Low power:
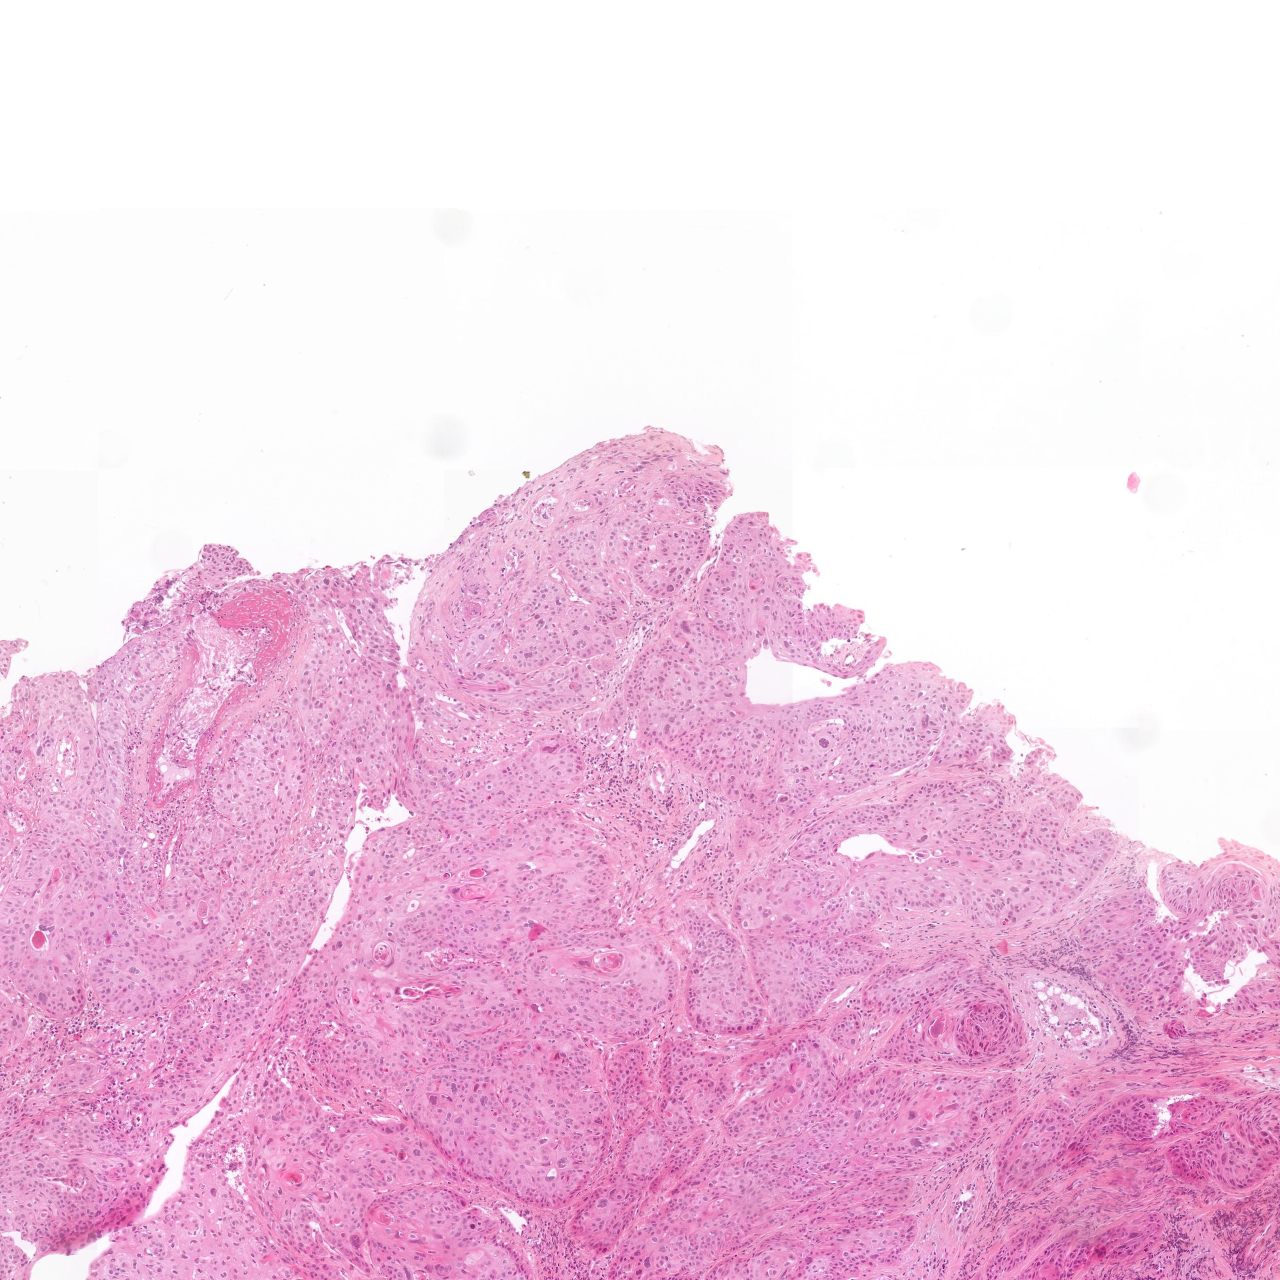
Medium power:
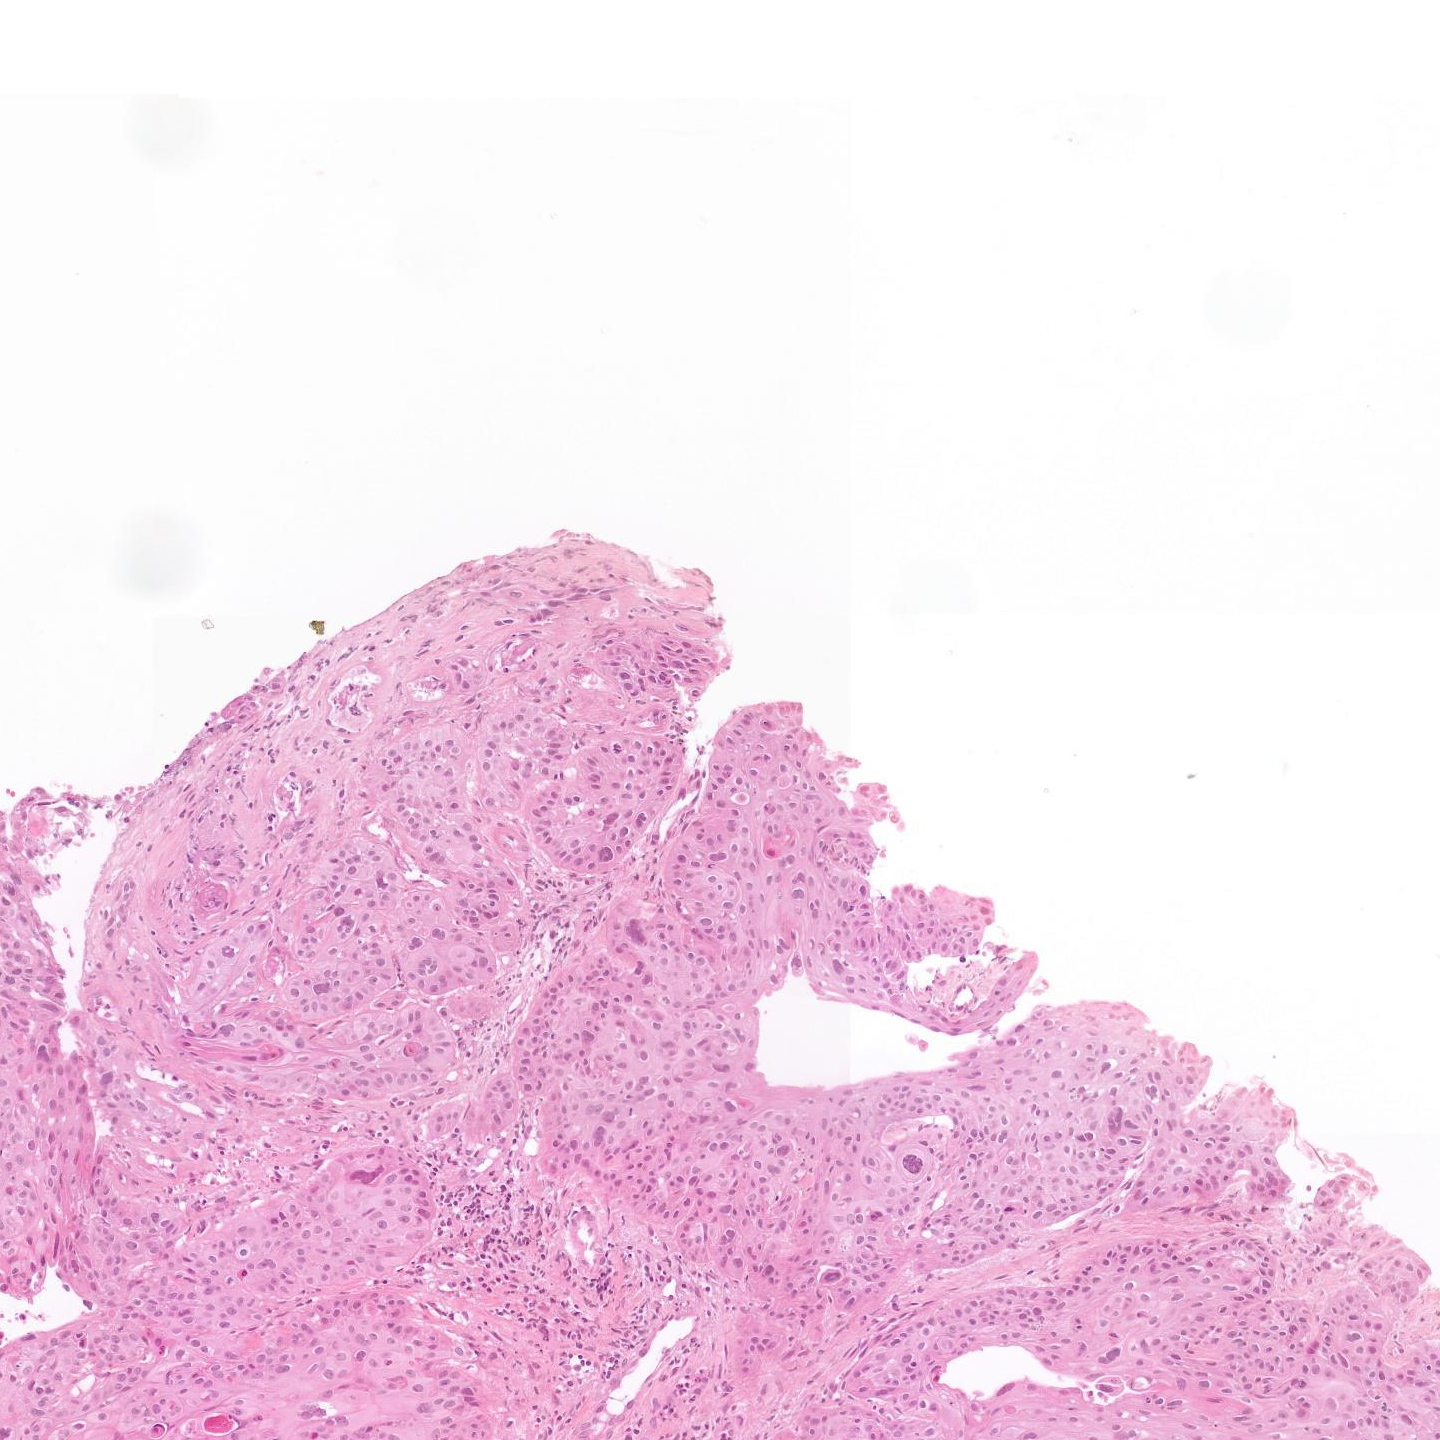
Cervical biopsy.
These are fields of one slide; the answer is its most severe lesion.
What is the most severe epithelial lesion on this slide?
Most severe finding on the slide: invasive cancer (squamous carcinoma).